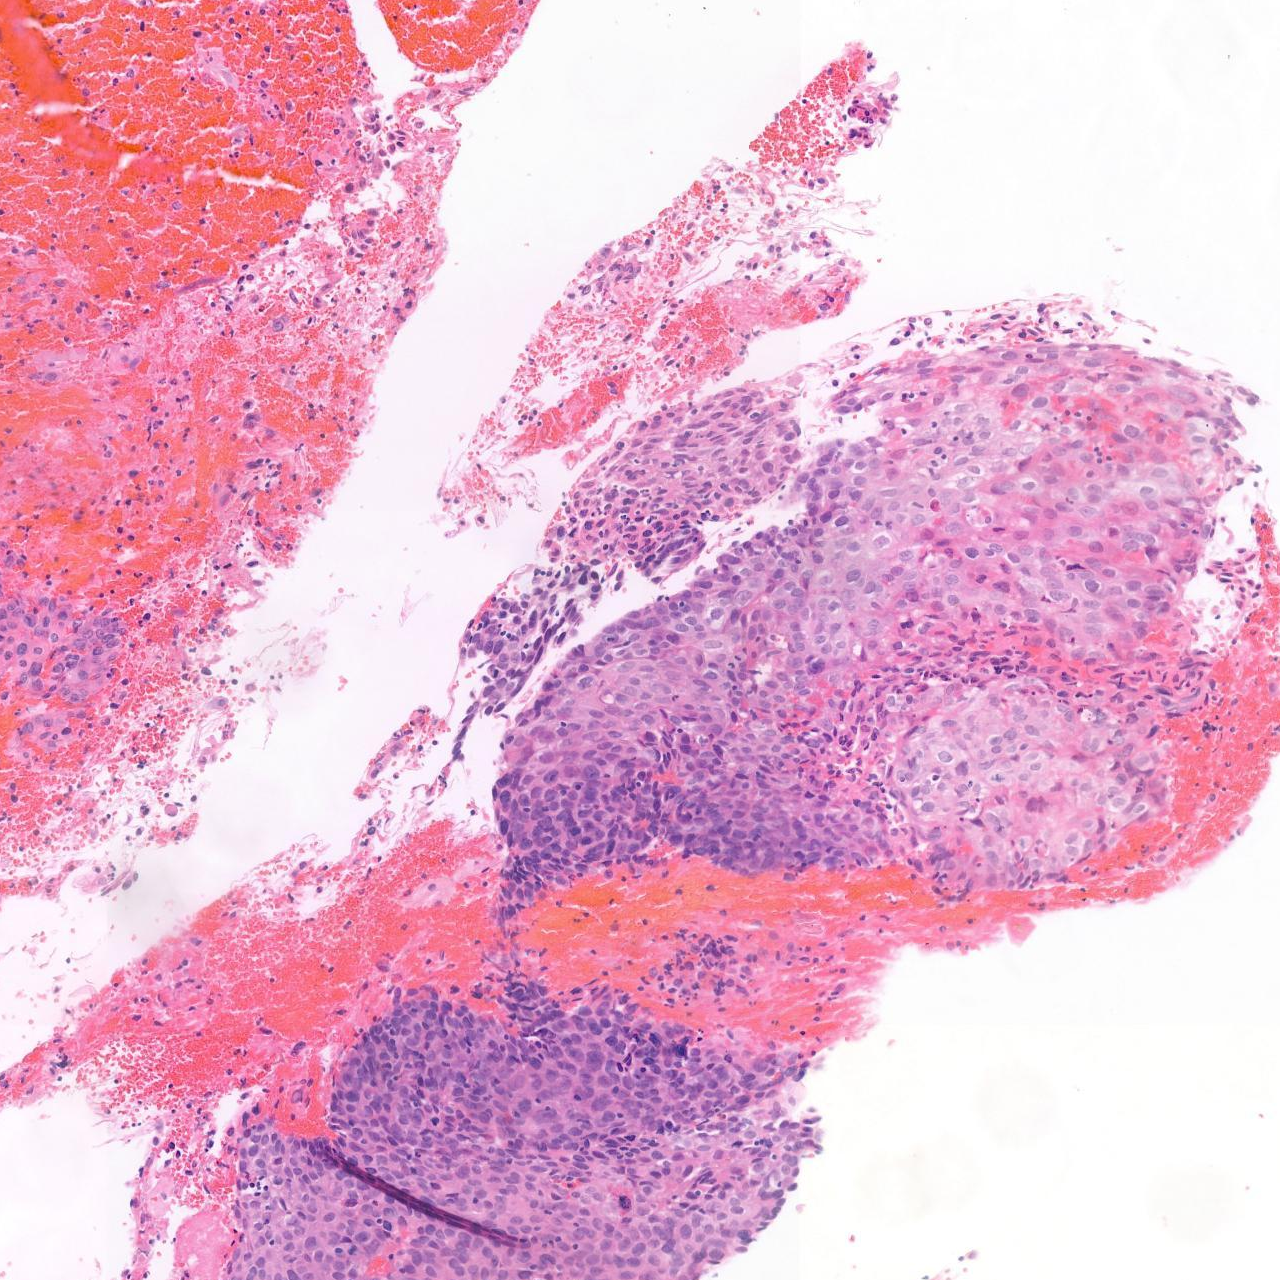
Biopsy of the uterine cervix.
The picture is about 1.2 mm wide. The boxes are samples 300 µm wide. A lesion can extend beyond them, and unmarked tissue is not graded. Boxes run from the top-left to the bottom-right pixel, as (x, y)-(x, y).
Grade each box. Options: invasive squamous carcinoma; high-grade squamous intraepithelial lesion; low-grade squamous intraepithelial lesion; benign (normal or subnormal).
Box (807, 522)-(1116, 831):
Invasive squamous carcinoma.